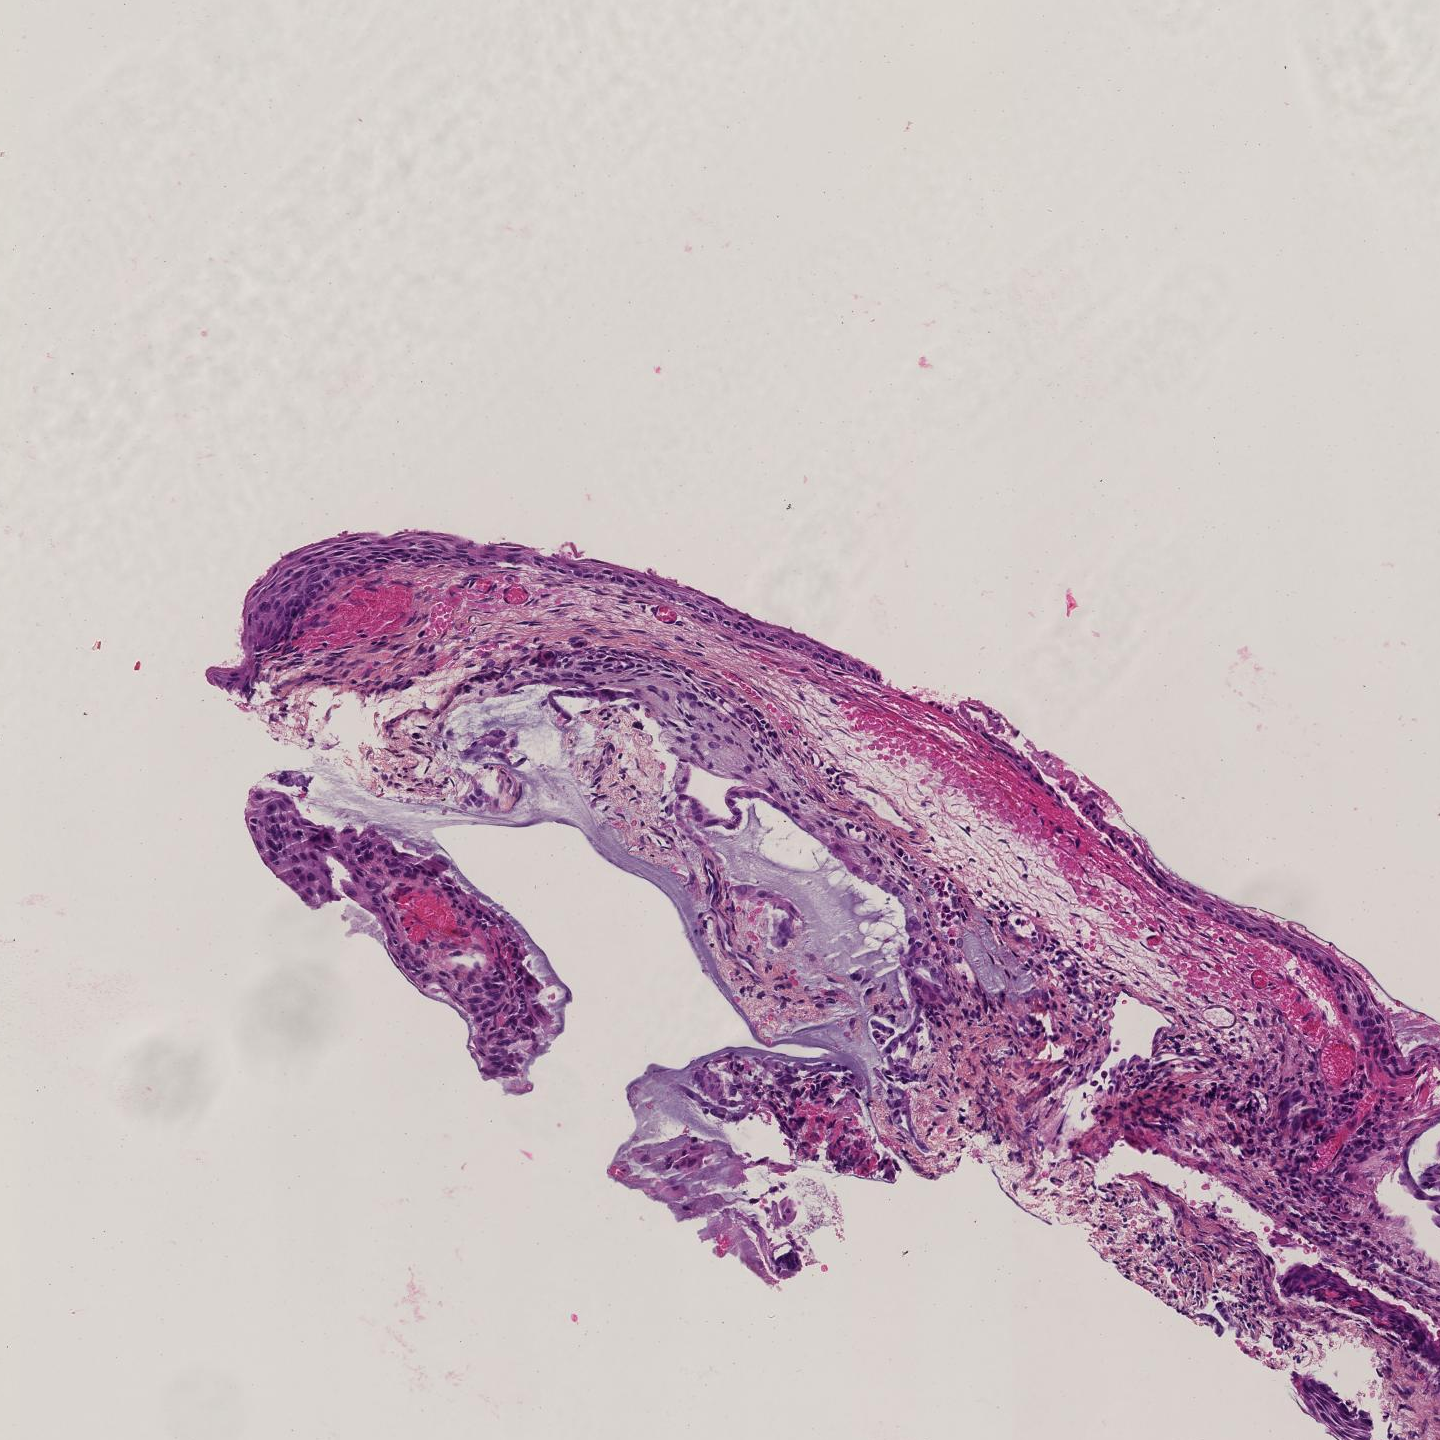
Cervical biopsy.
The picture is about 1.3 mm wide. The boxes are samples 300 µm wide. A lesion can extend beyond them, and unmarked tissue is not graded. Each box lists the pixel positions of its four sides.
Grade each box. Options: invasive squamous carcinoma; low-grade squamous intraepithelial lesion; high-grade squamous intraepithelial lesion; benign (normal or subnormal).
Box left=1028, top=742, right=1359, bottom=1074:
Benign (normal or subnormal).
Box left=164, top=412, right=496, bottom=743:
Benign (normal or subnormal).
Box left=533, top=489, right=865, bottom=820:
Benign (normal or subnormal).